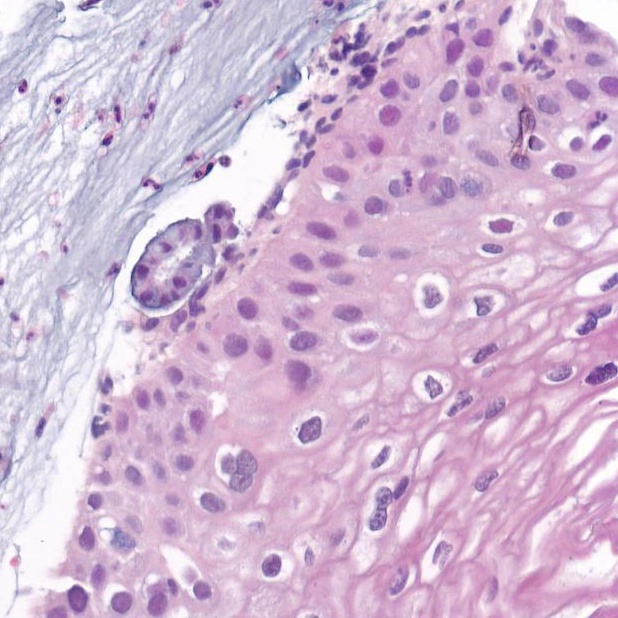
Biopsy of the uterine cervix.
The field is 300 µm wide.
LSIL (low-grade squamous intraepithelial lesion).